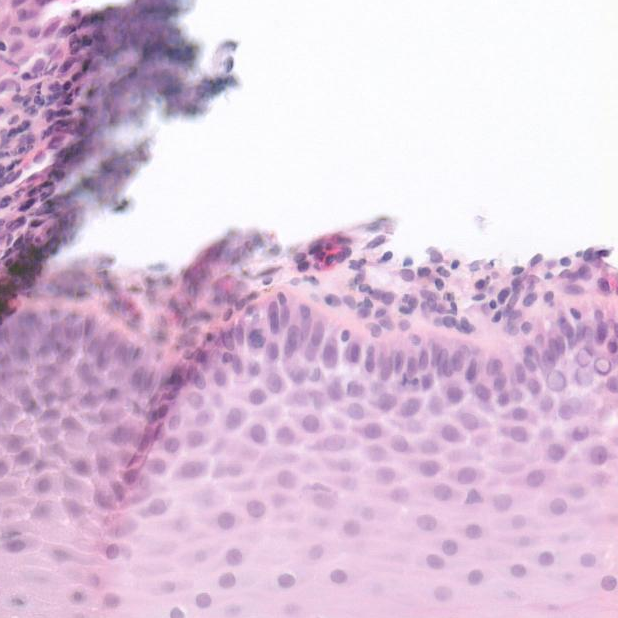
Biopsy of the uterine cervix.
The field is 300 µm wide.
Benign (normal or subnormal).